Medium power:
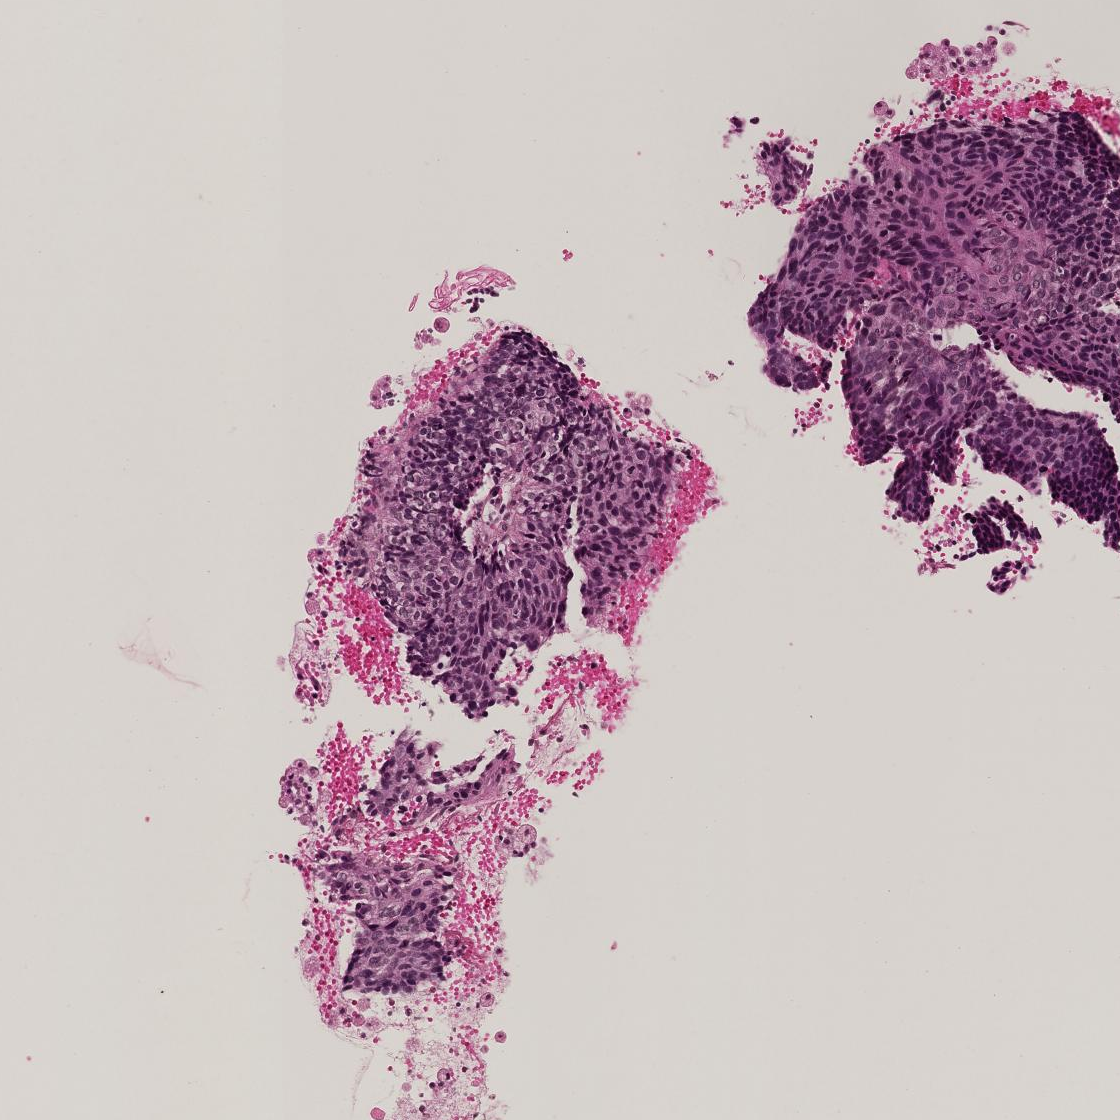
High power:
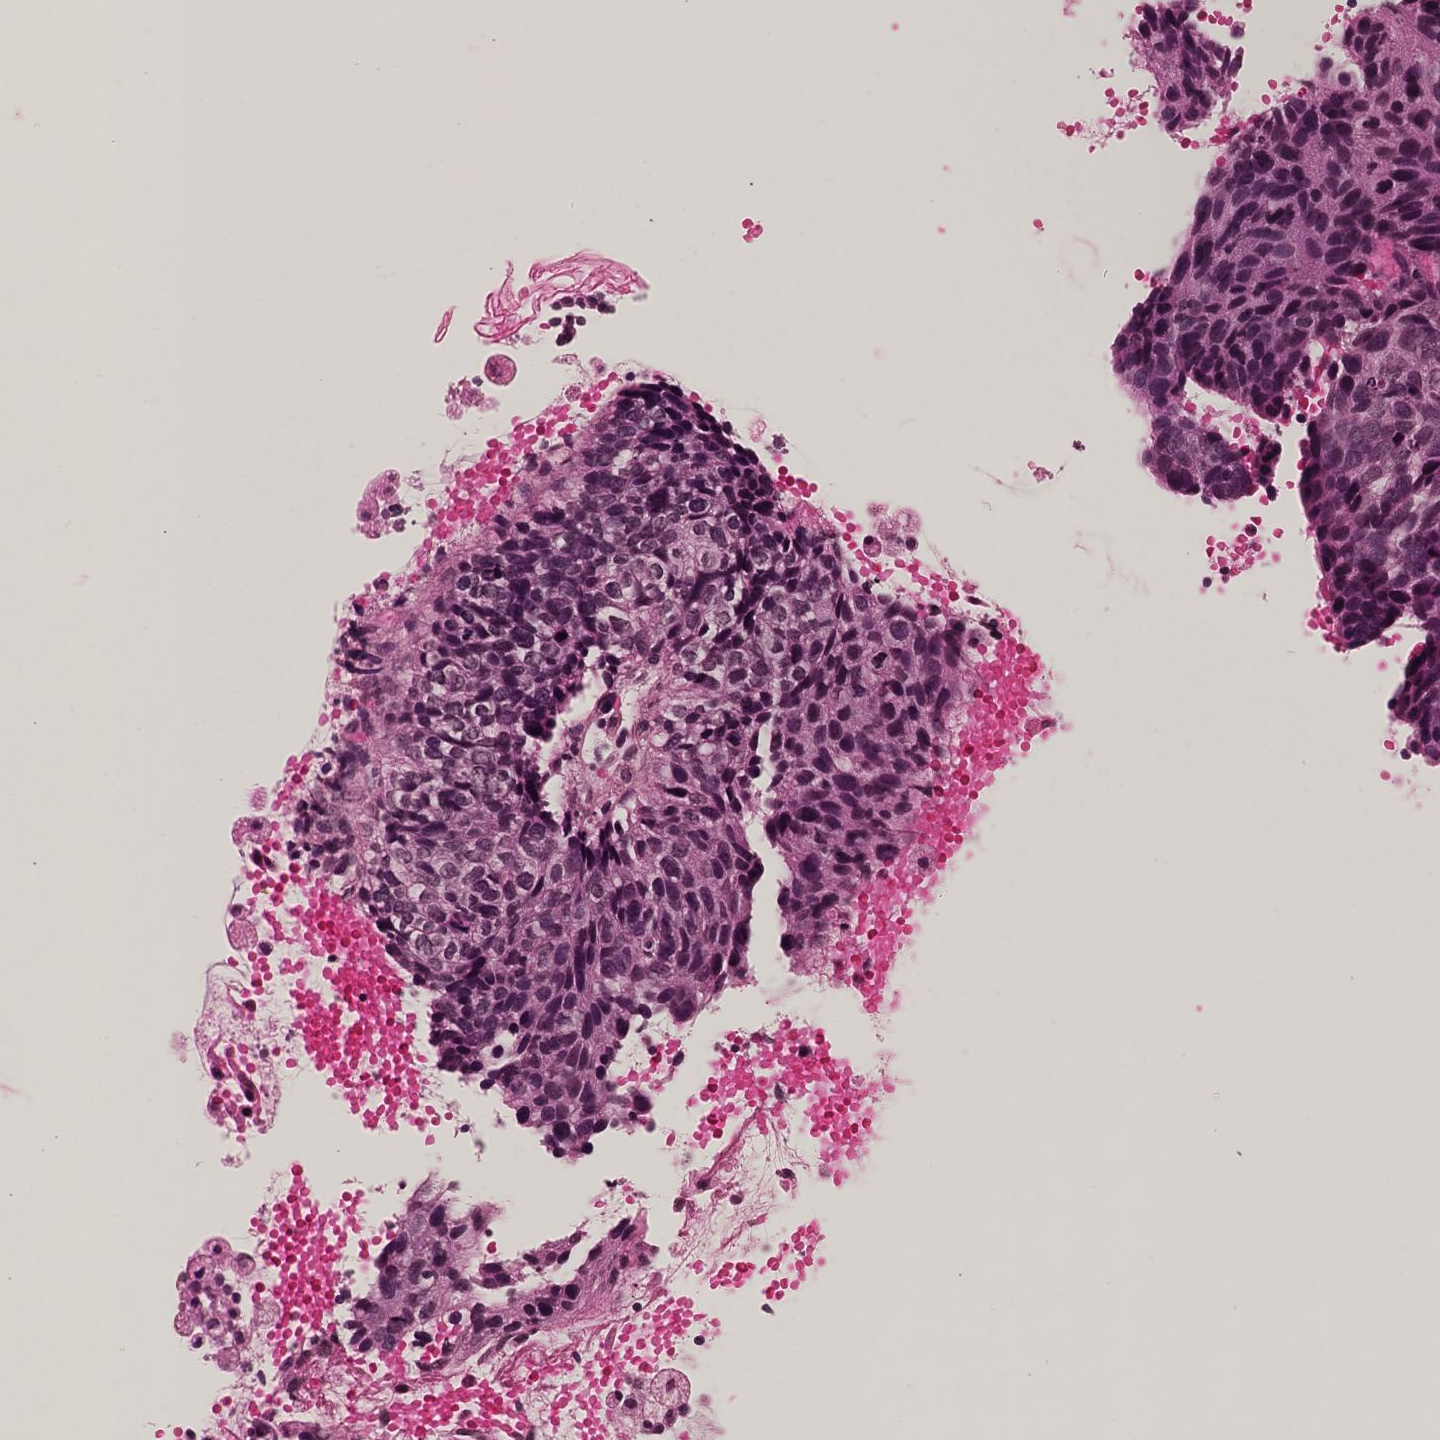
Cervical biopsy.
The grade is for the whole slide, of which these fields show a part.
Most severe finding on the slide: high-grade squamous intraepithelial lesion.